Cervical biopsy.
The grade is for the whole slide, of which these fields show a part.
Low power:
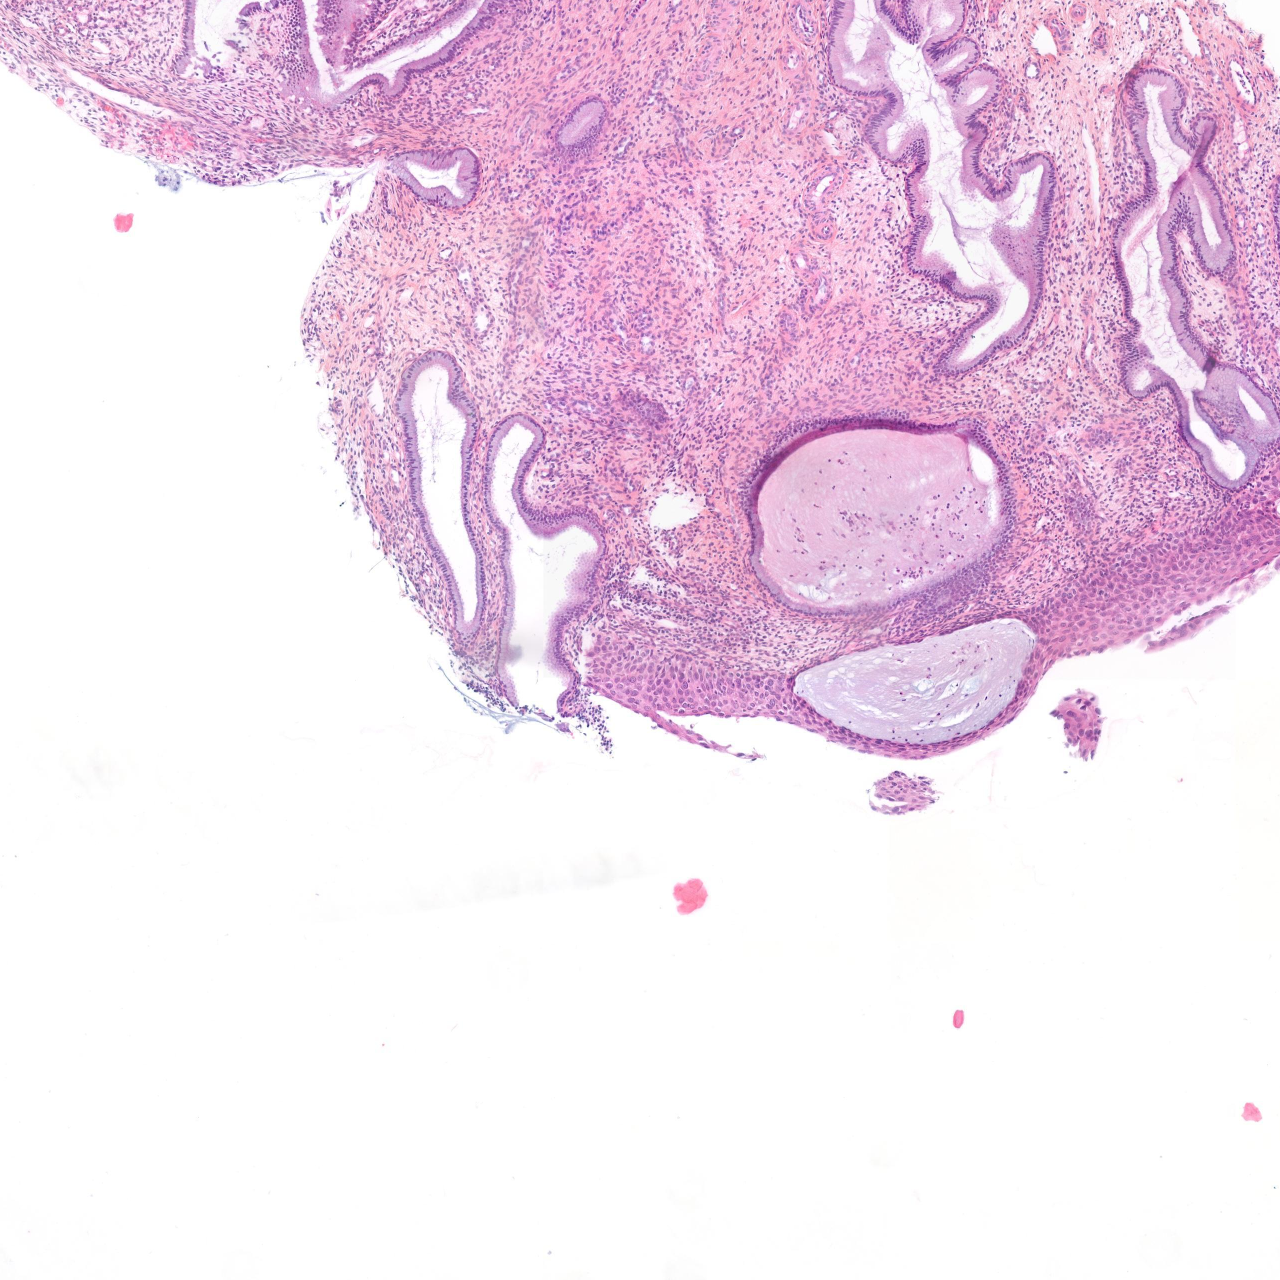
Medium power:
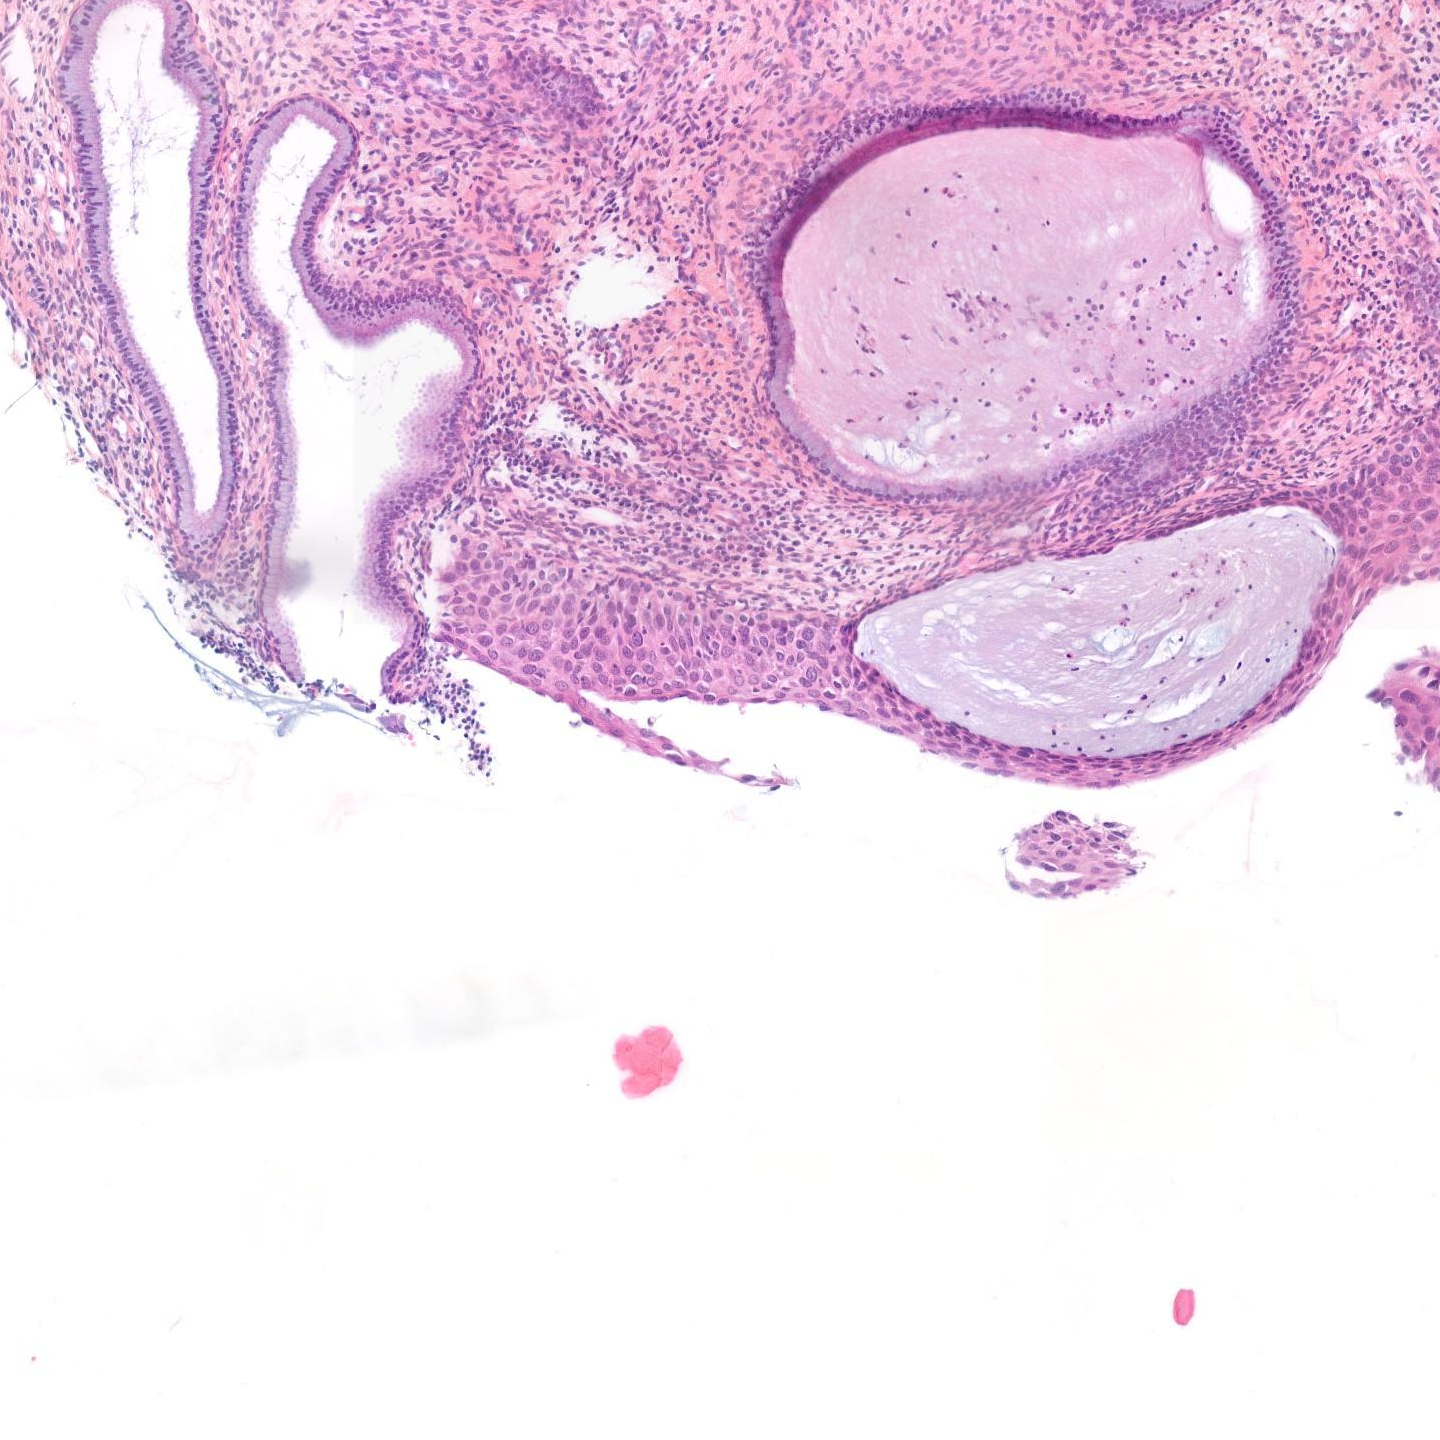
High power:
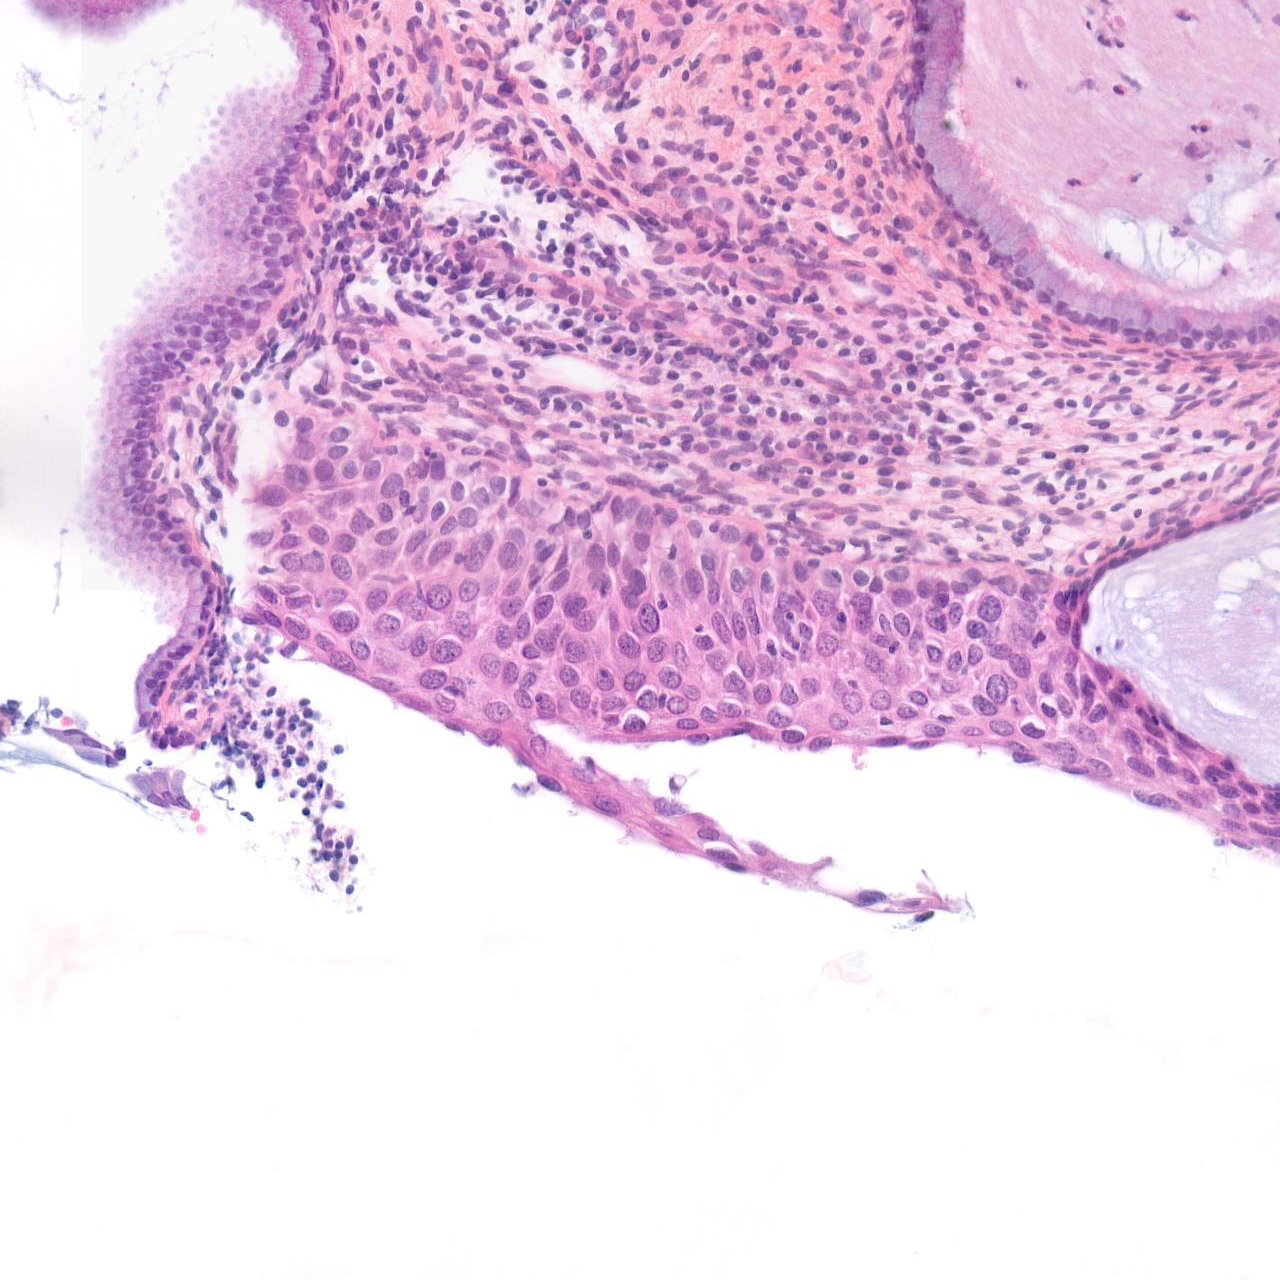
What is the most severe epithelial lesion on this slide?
Slide grade: HSIL (high-grade squamous intraepithelial lesion).